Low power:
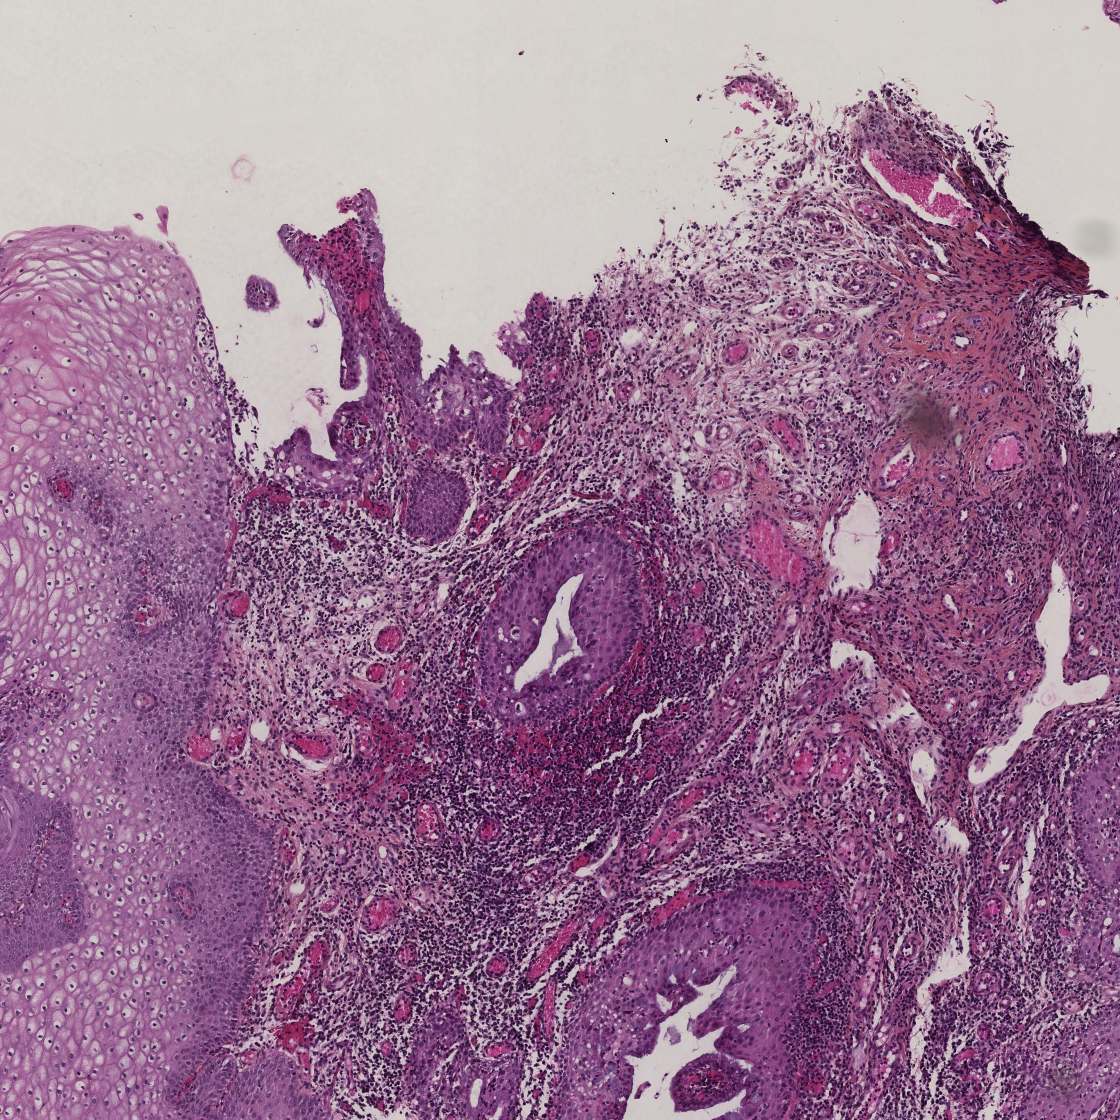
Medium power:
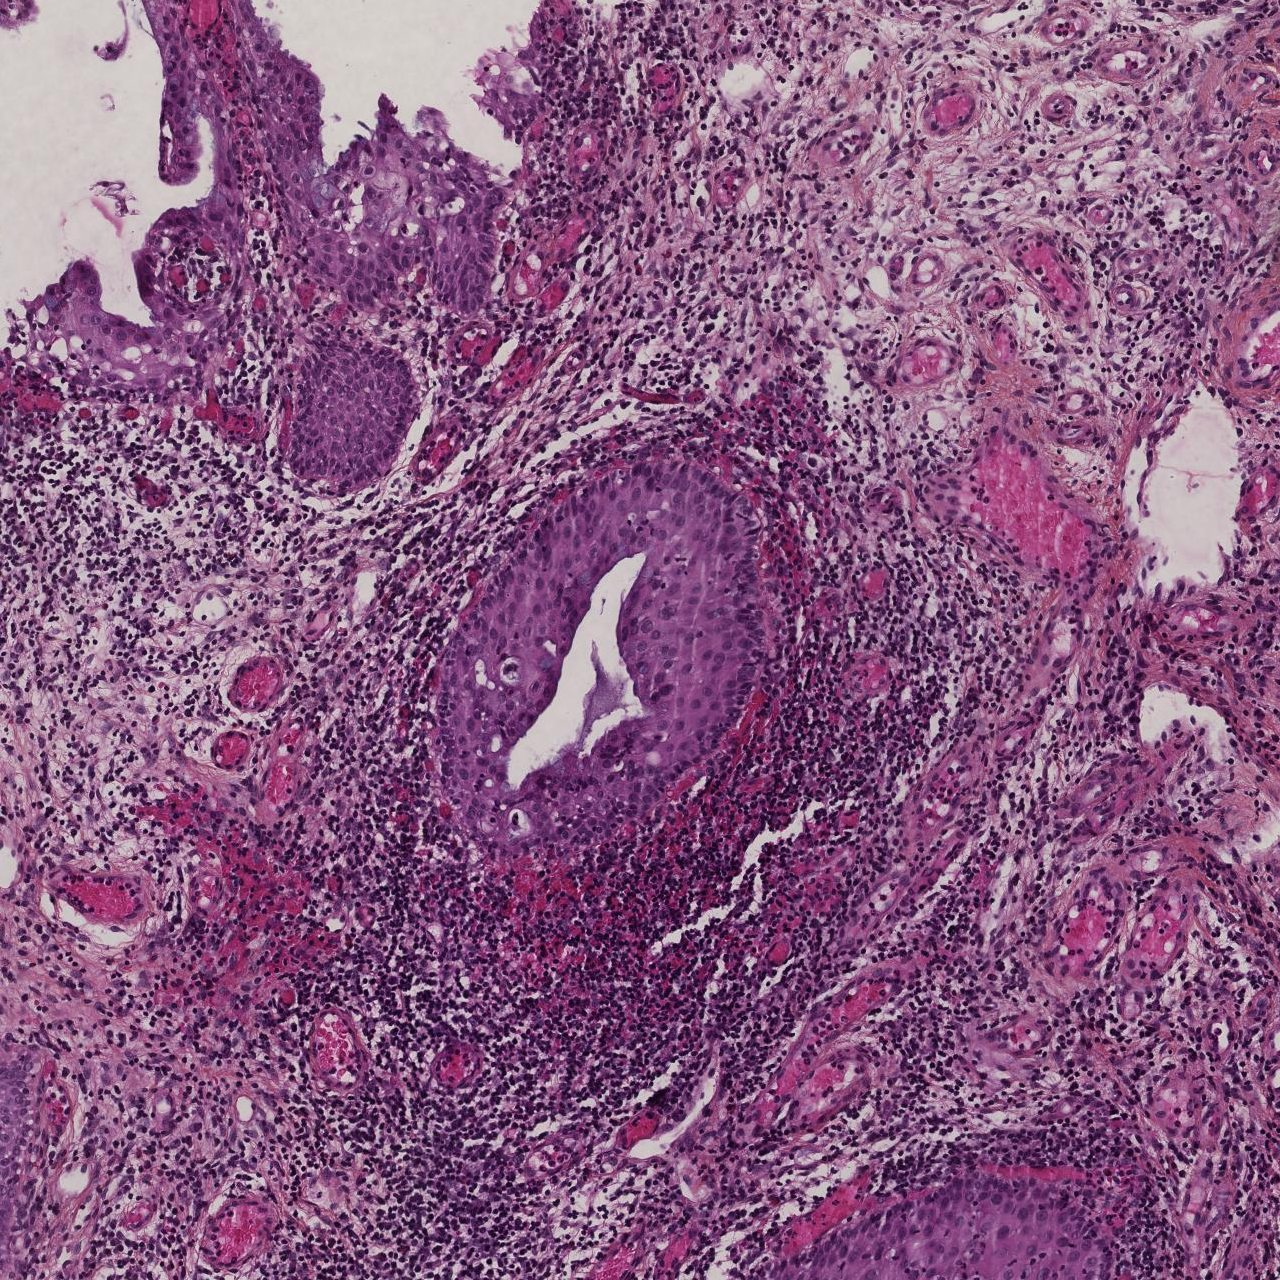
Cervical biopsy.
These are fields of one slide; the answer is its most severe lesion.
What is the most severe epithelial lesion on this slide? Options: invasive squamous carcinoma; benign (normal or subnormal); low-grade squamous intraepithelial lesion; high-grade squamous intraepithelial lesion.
Benign (normal or subnormal).